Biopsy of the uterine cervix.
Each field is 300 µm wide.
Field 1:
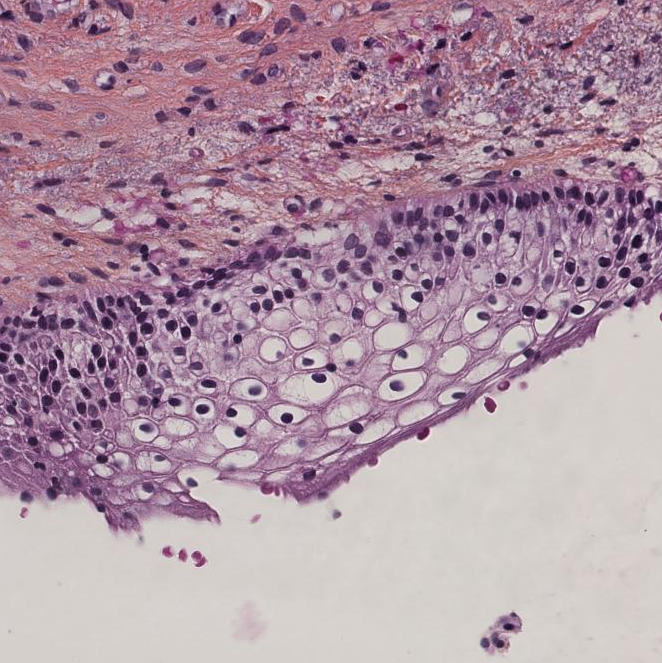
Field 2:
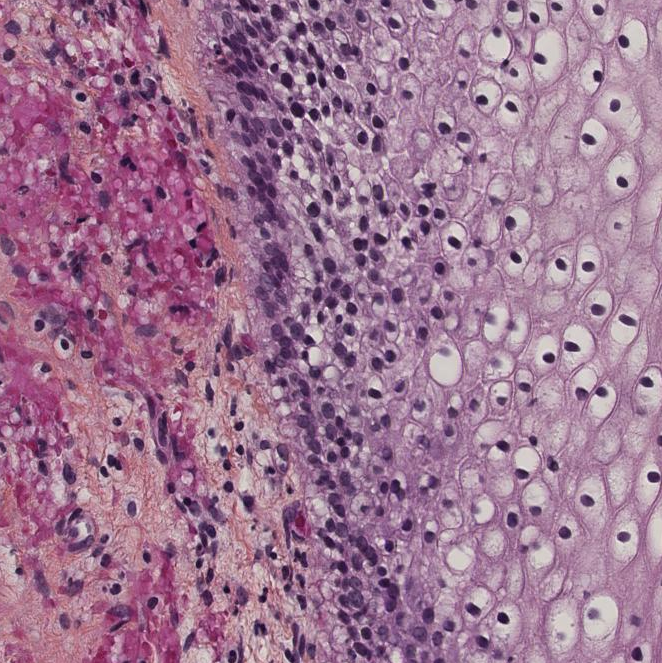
Field 1: benign.
Field 2: benign.